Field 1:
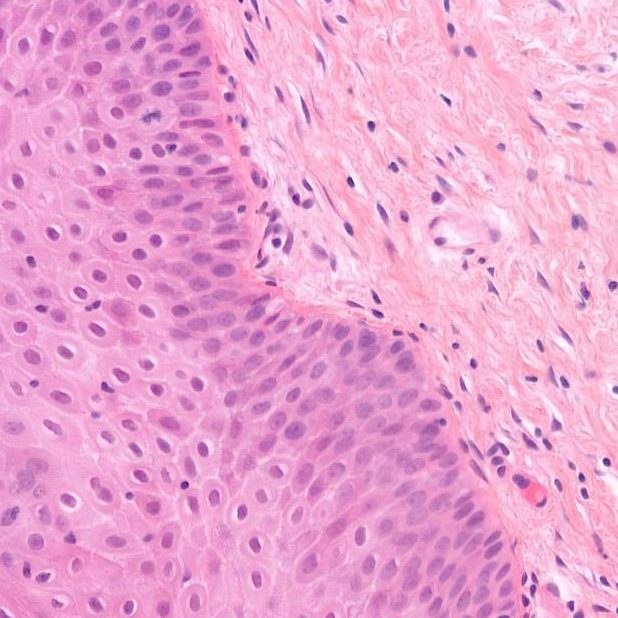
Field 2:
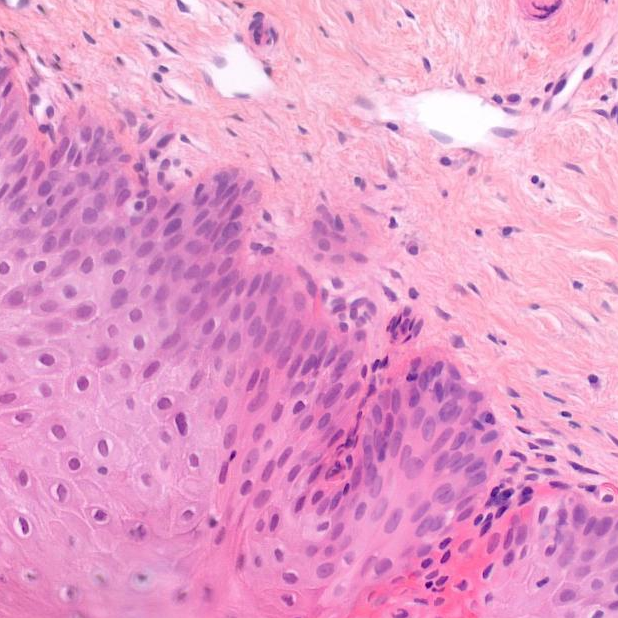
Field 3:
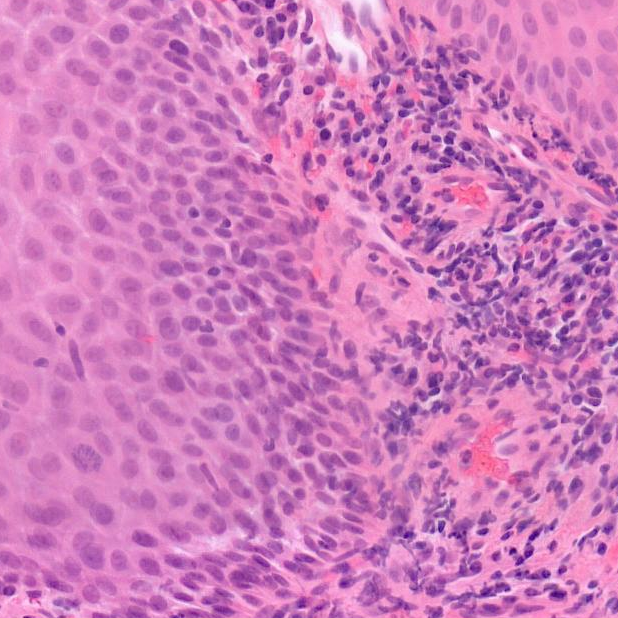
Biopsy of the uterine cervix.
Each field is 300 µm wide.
Field 1: benign (normal or subnormal).
Field 2: benign (normal or subnormal).
Field 3: benign (normal or subnormal).